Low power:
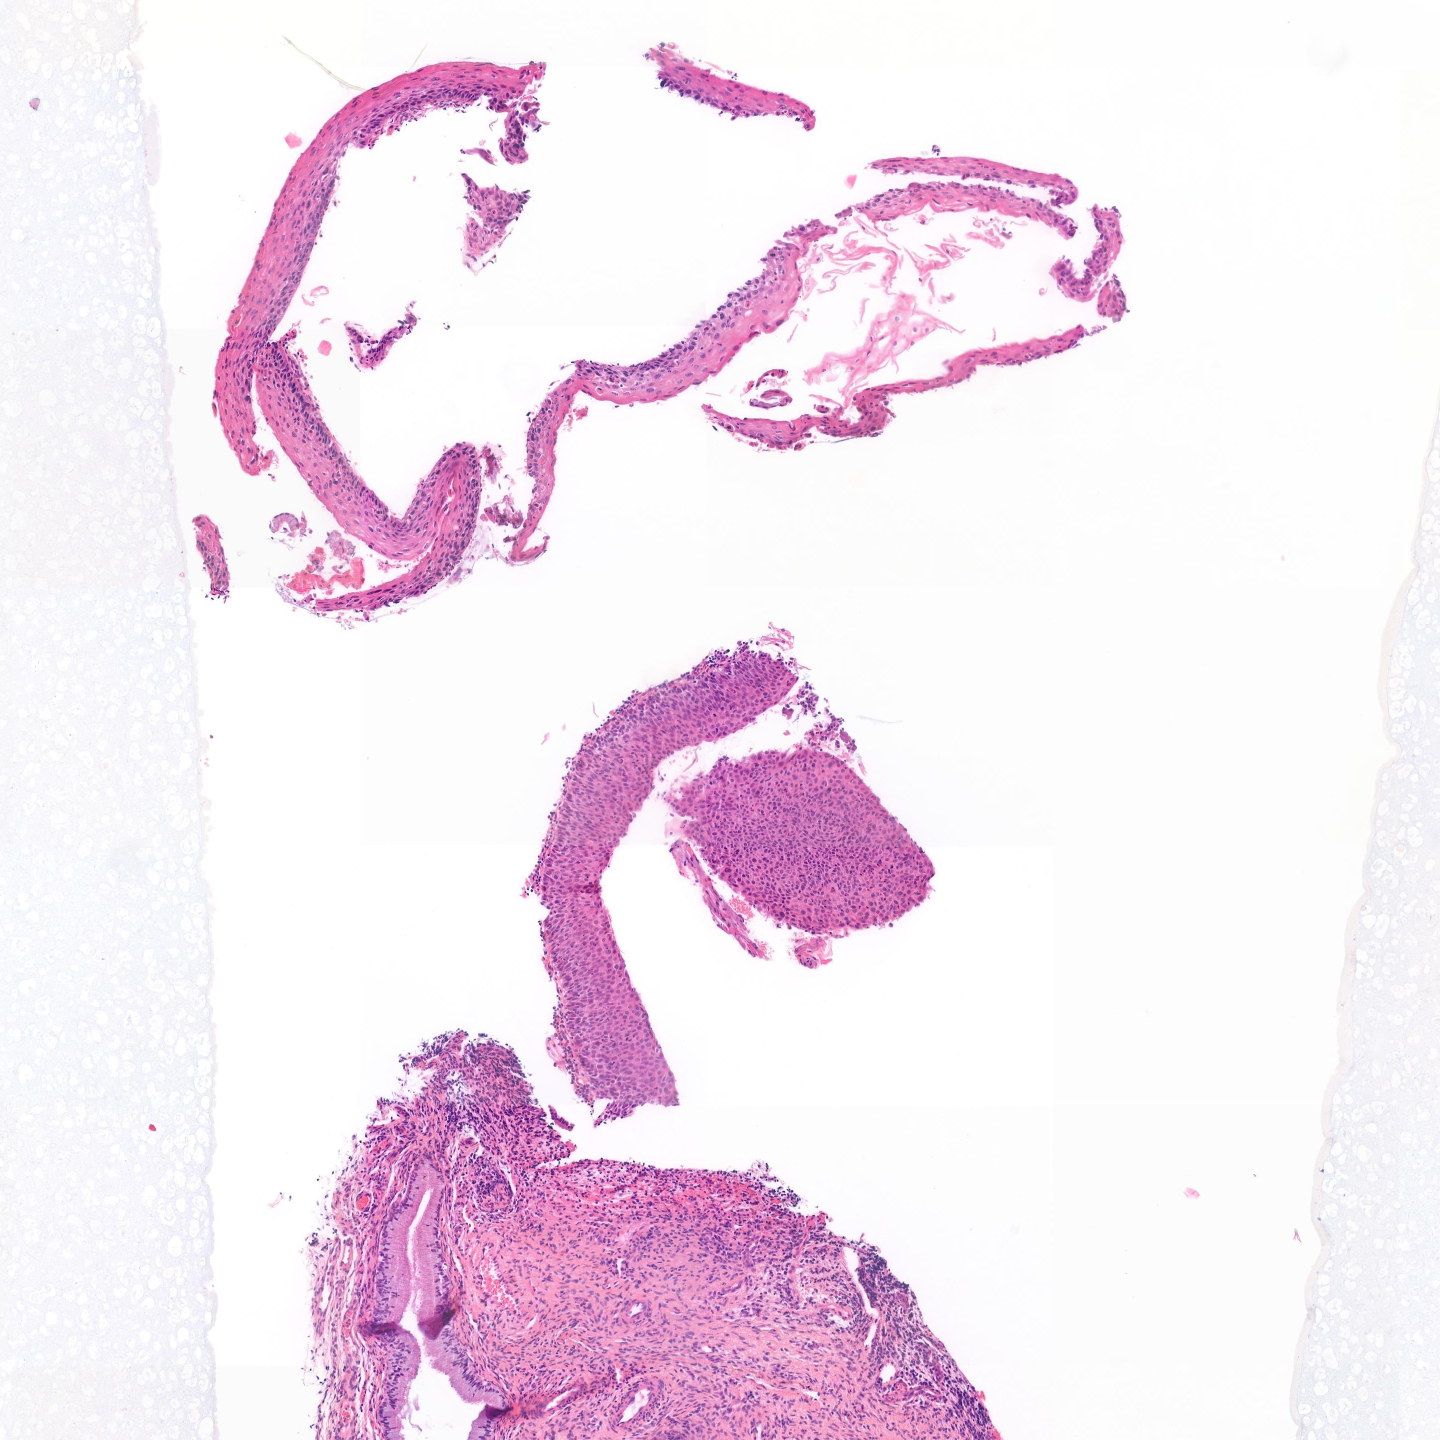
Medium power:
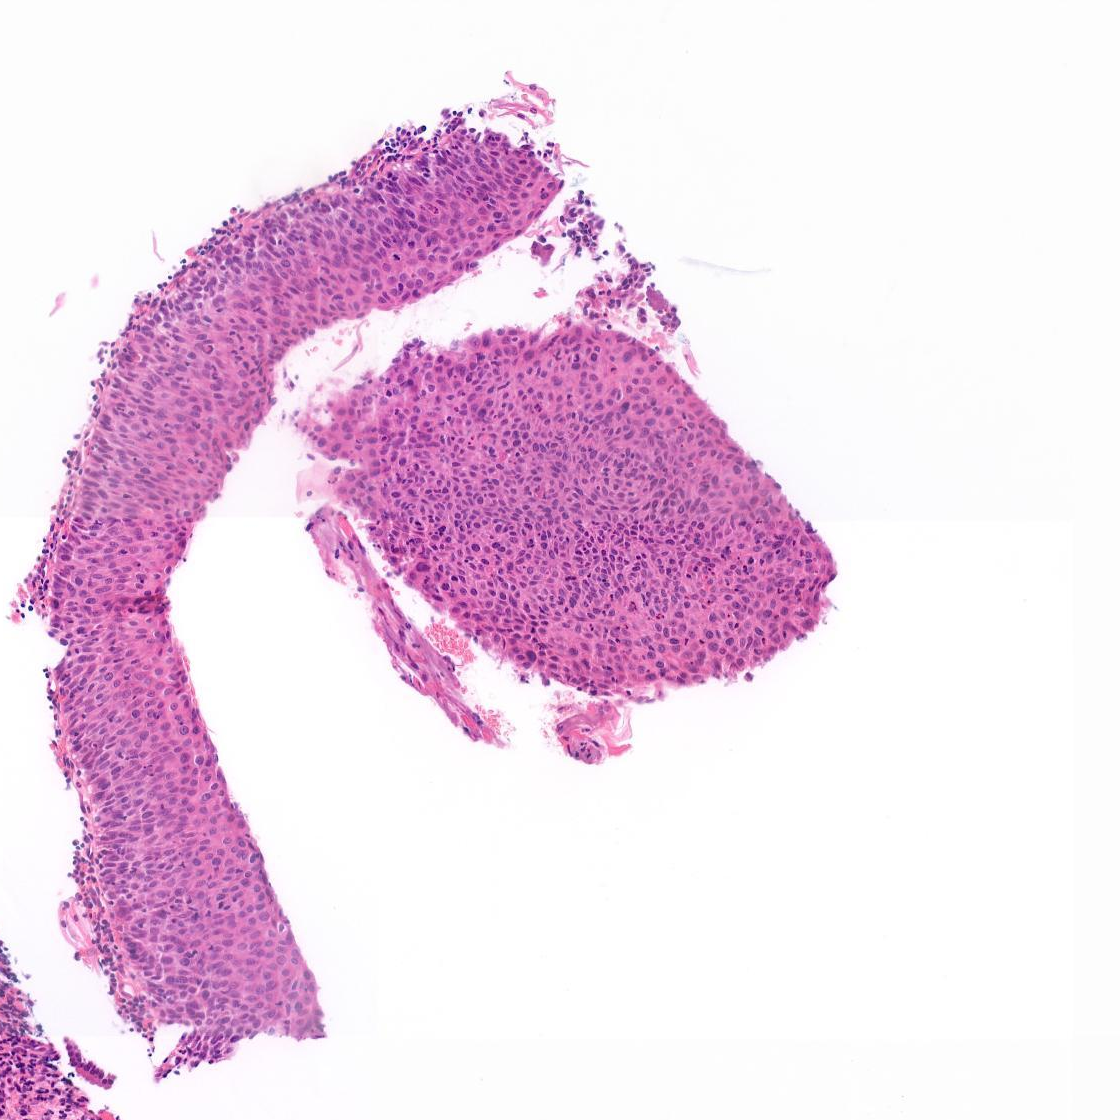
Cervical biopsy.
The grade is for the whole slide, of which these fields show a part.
HSIL (high-grade squamous intraepithelial lesion).